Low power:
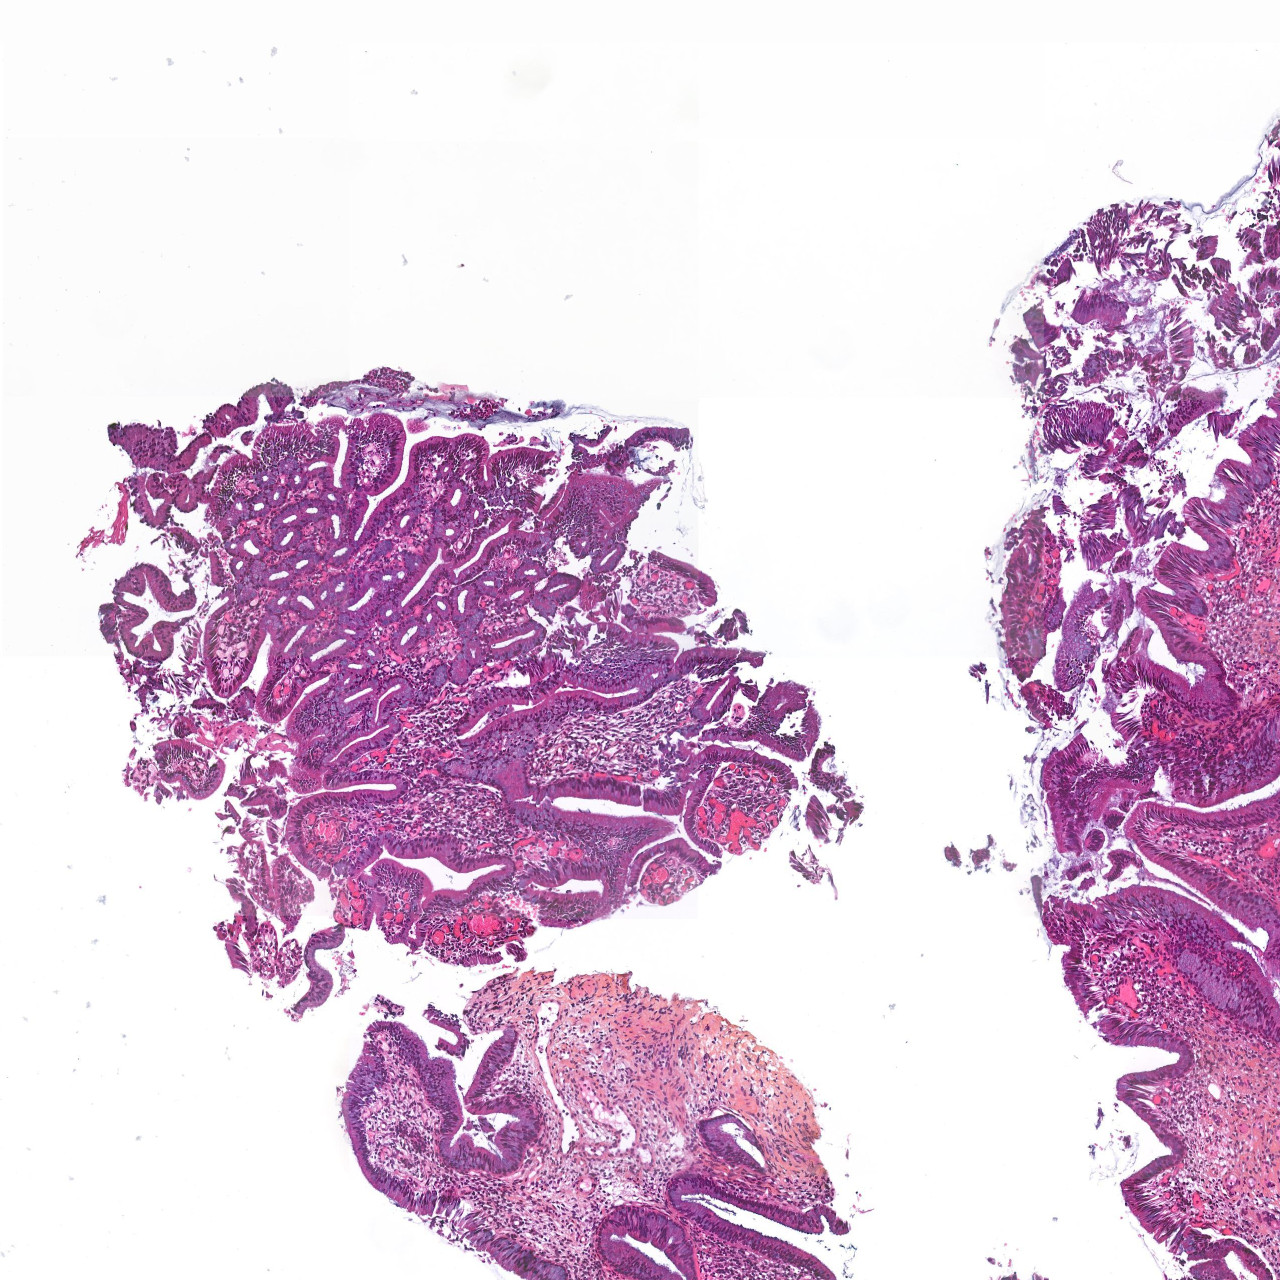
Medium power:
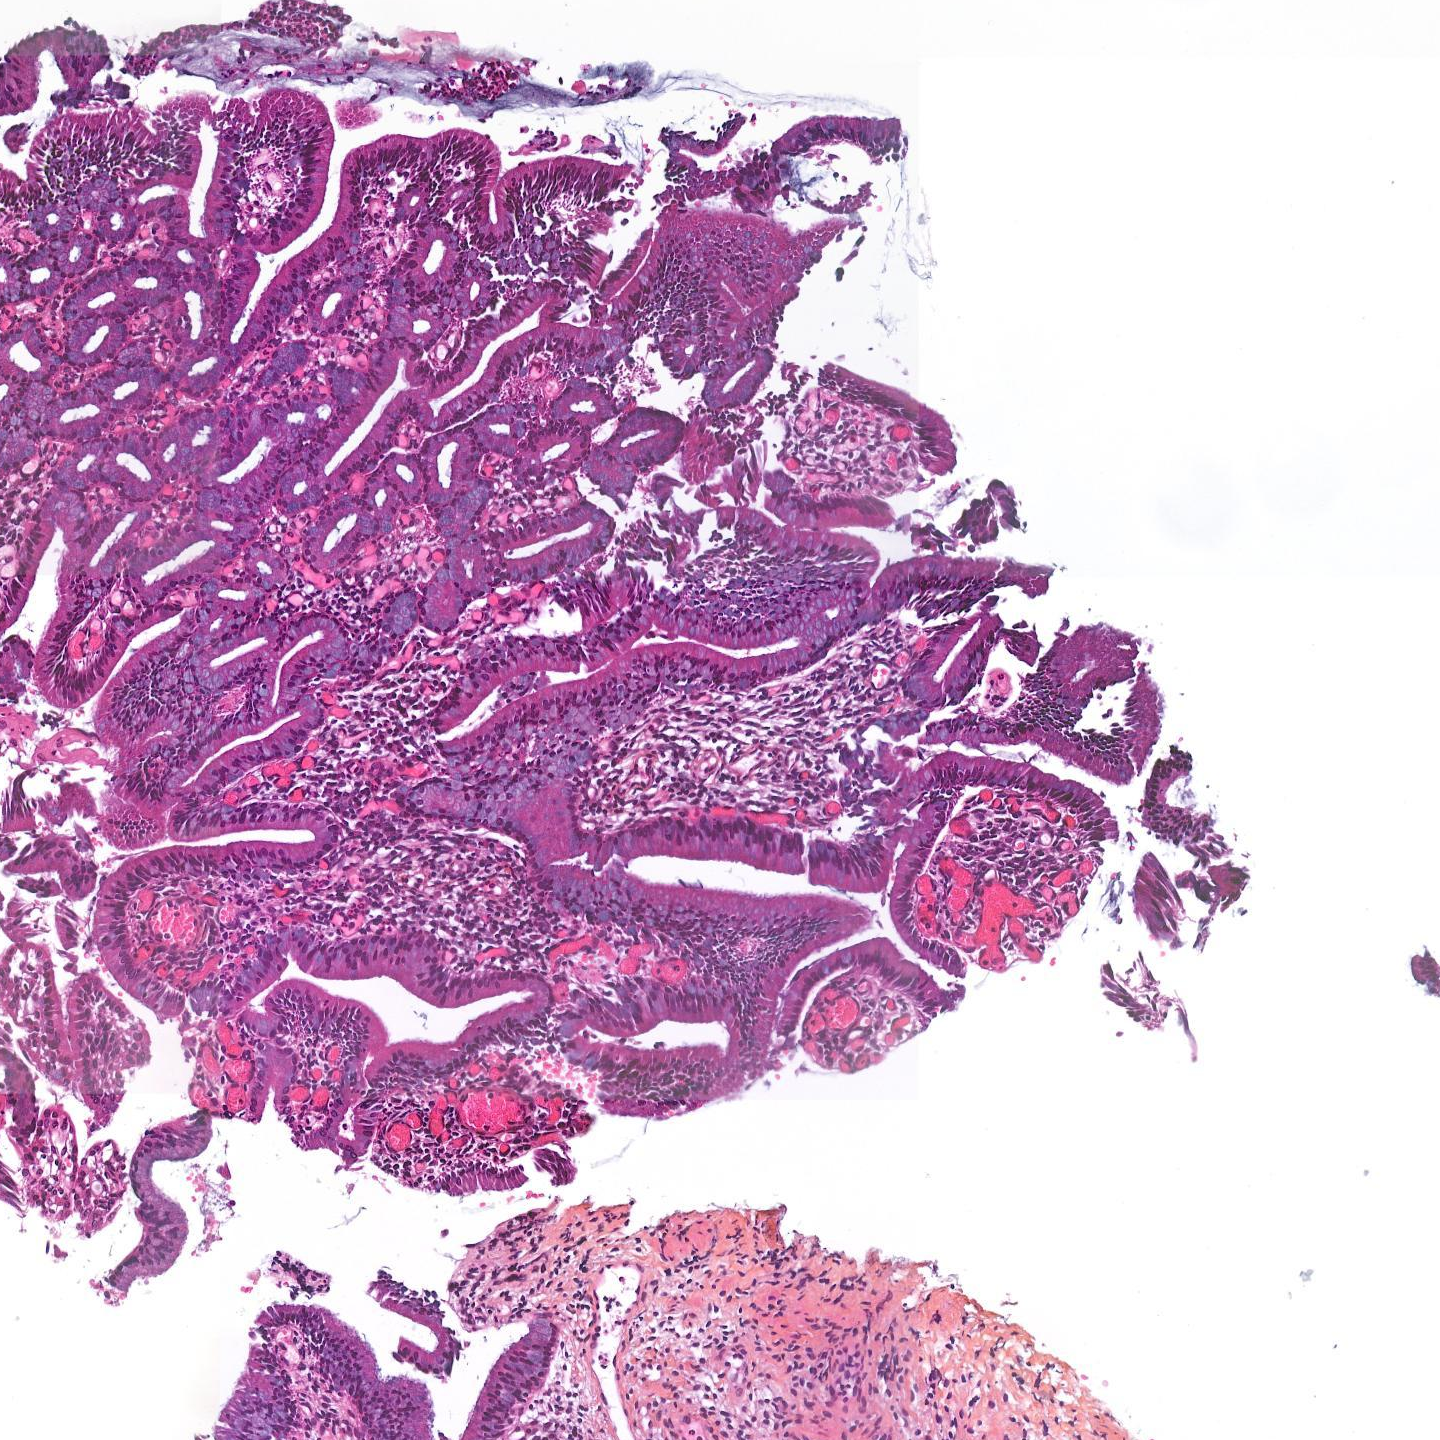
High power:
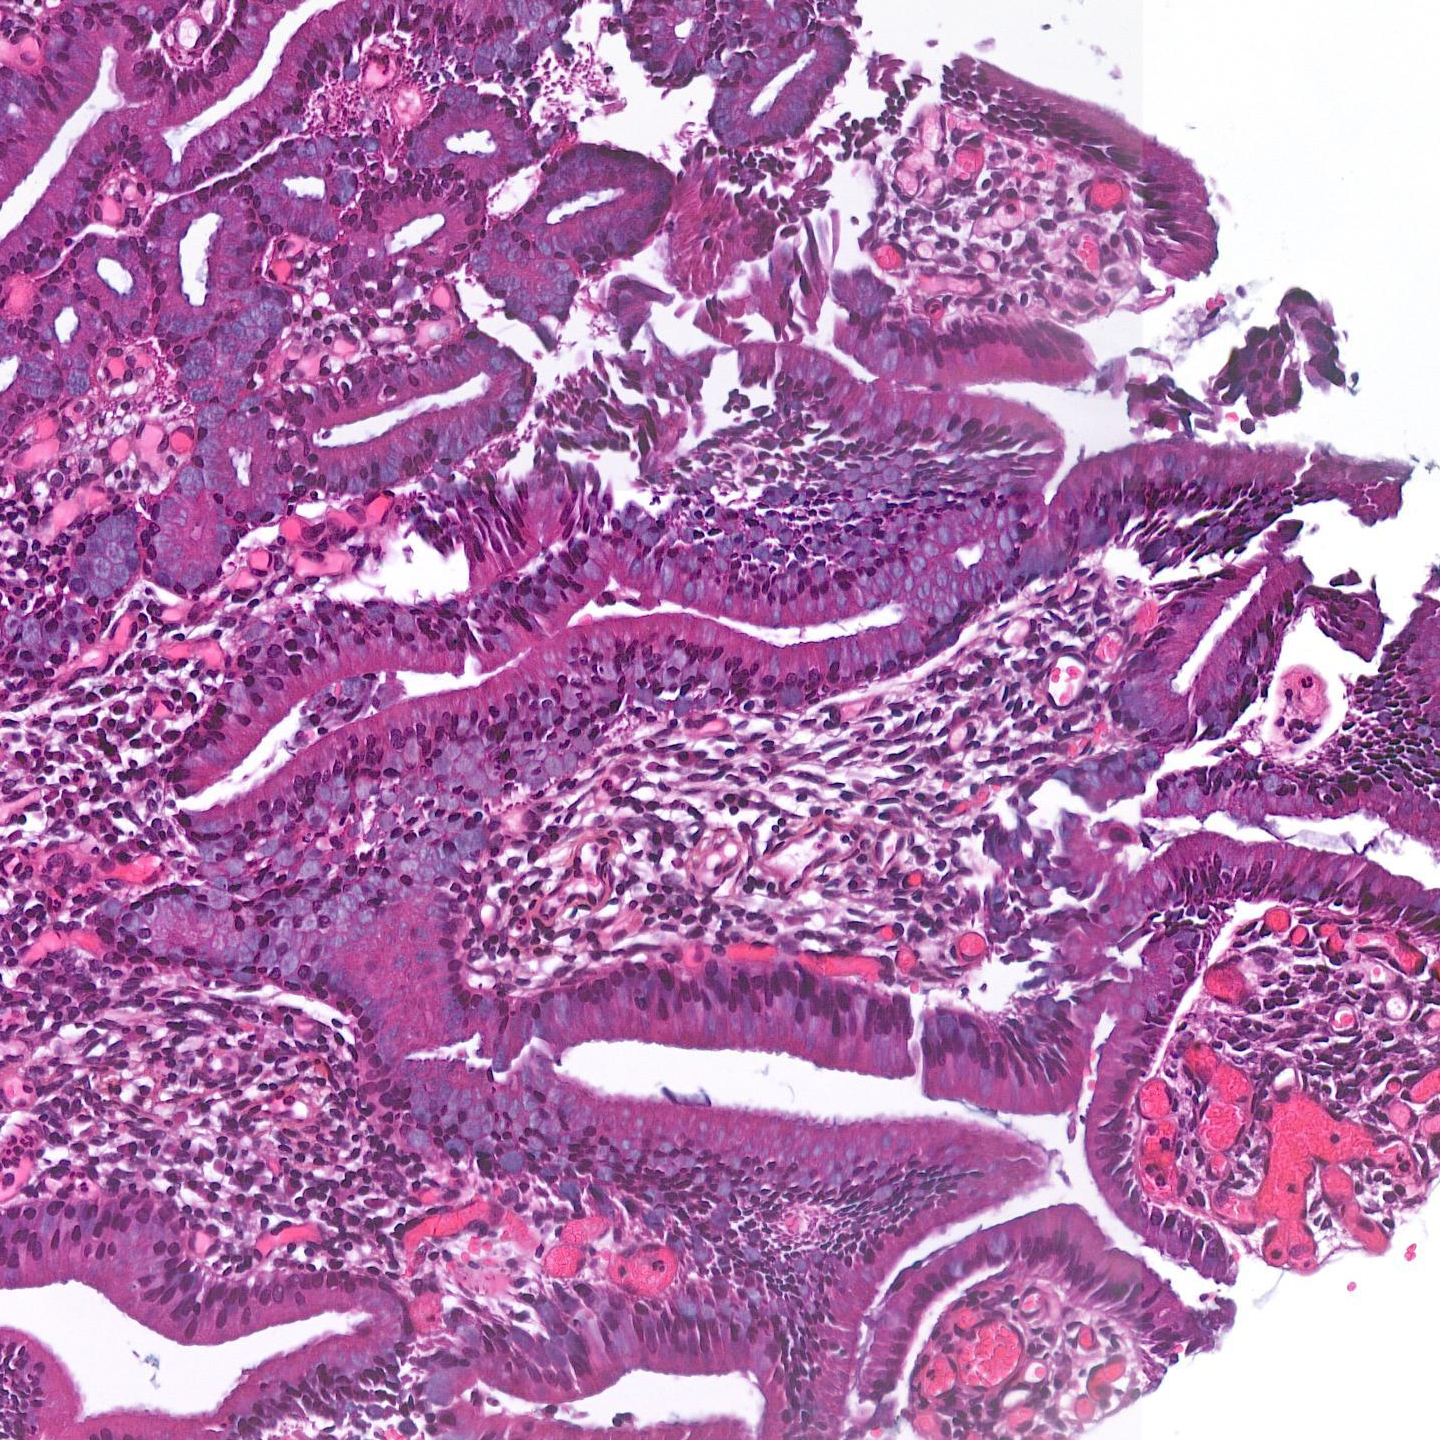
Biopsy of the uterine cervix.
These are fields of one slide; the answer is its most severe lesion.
Slide grade: benign.